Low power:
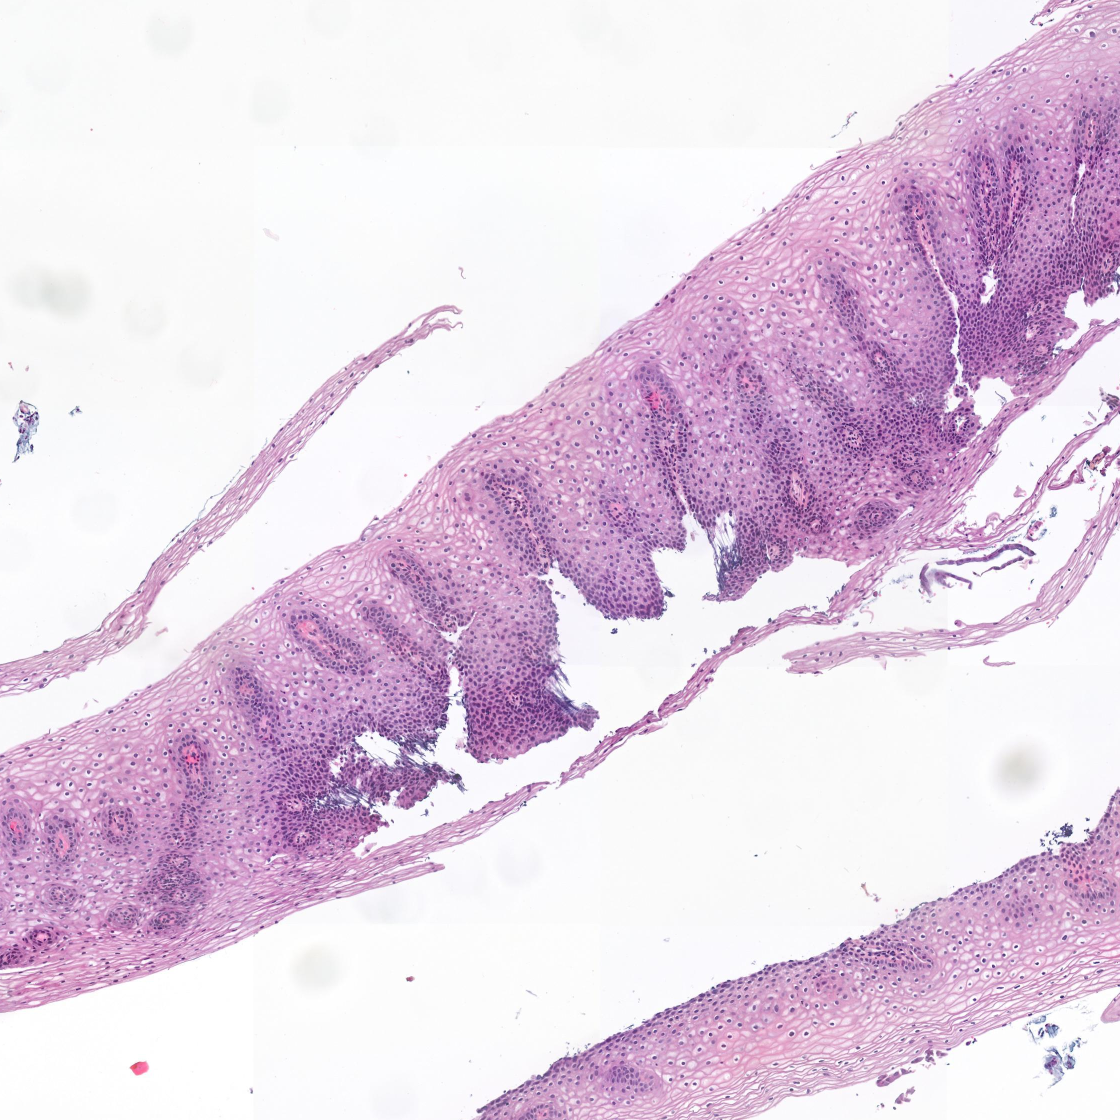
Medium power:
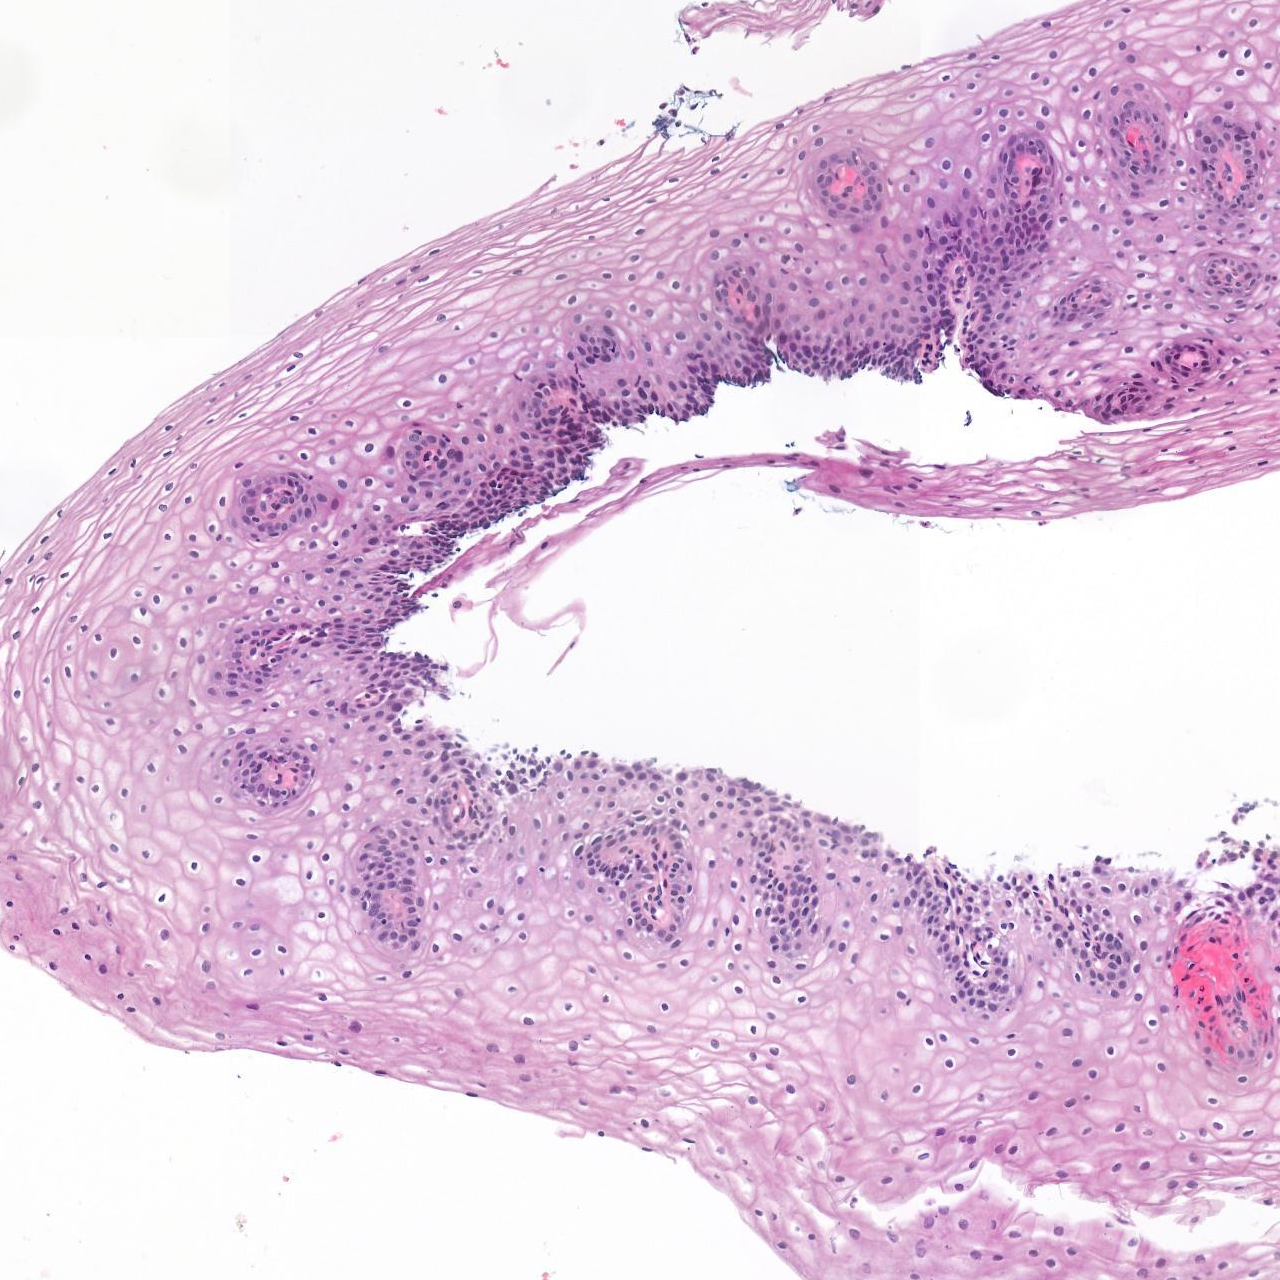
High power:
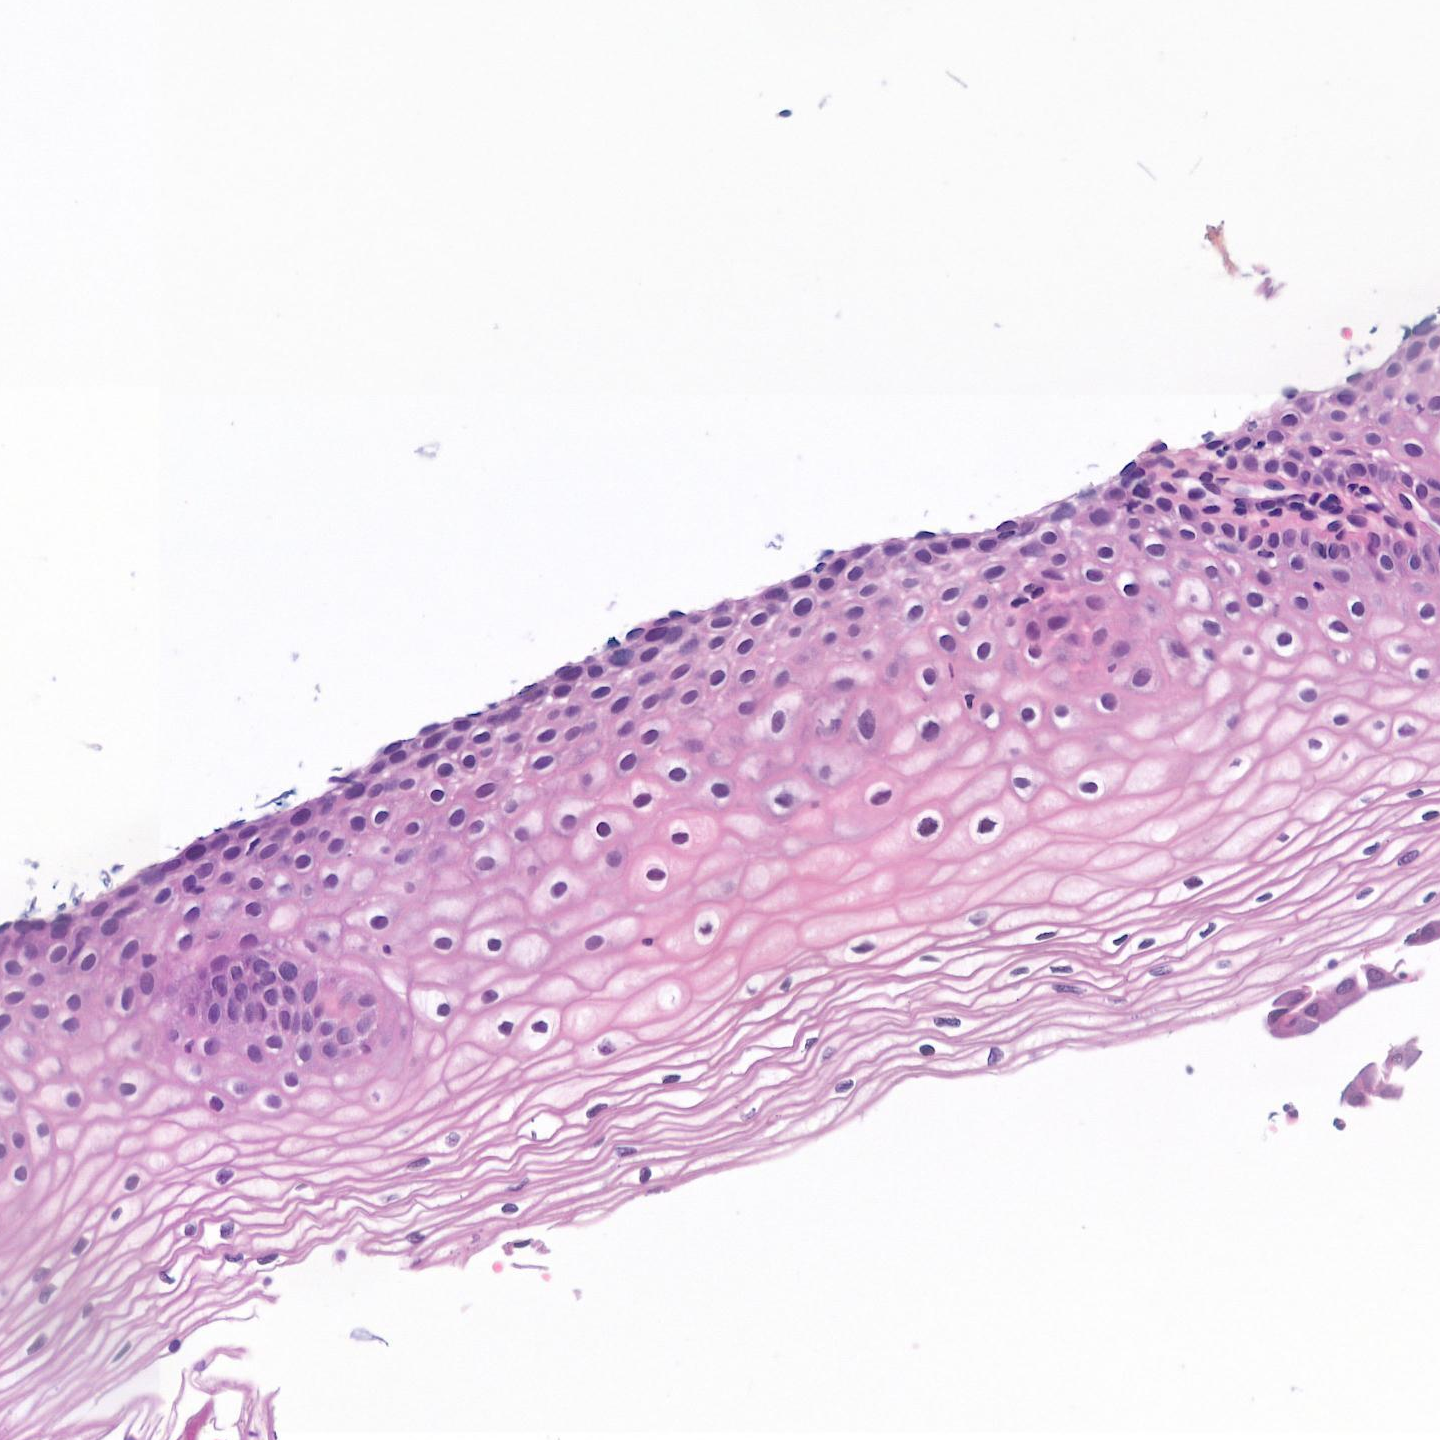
Cervical biopsy.
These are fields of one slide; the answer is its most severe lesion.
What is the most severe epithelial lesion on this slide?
Benign.